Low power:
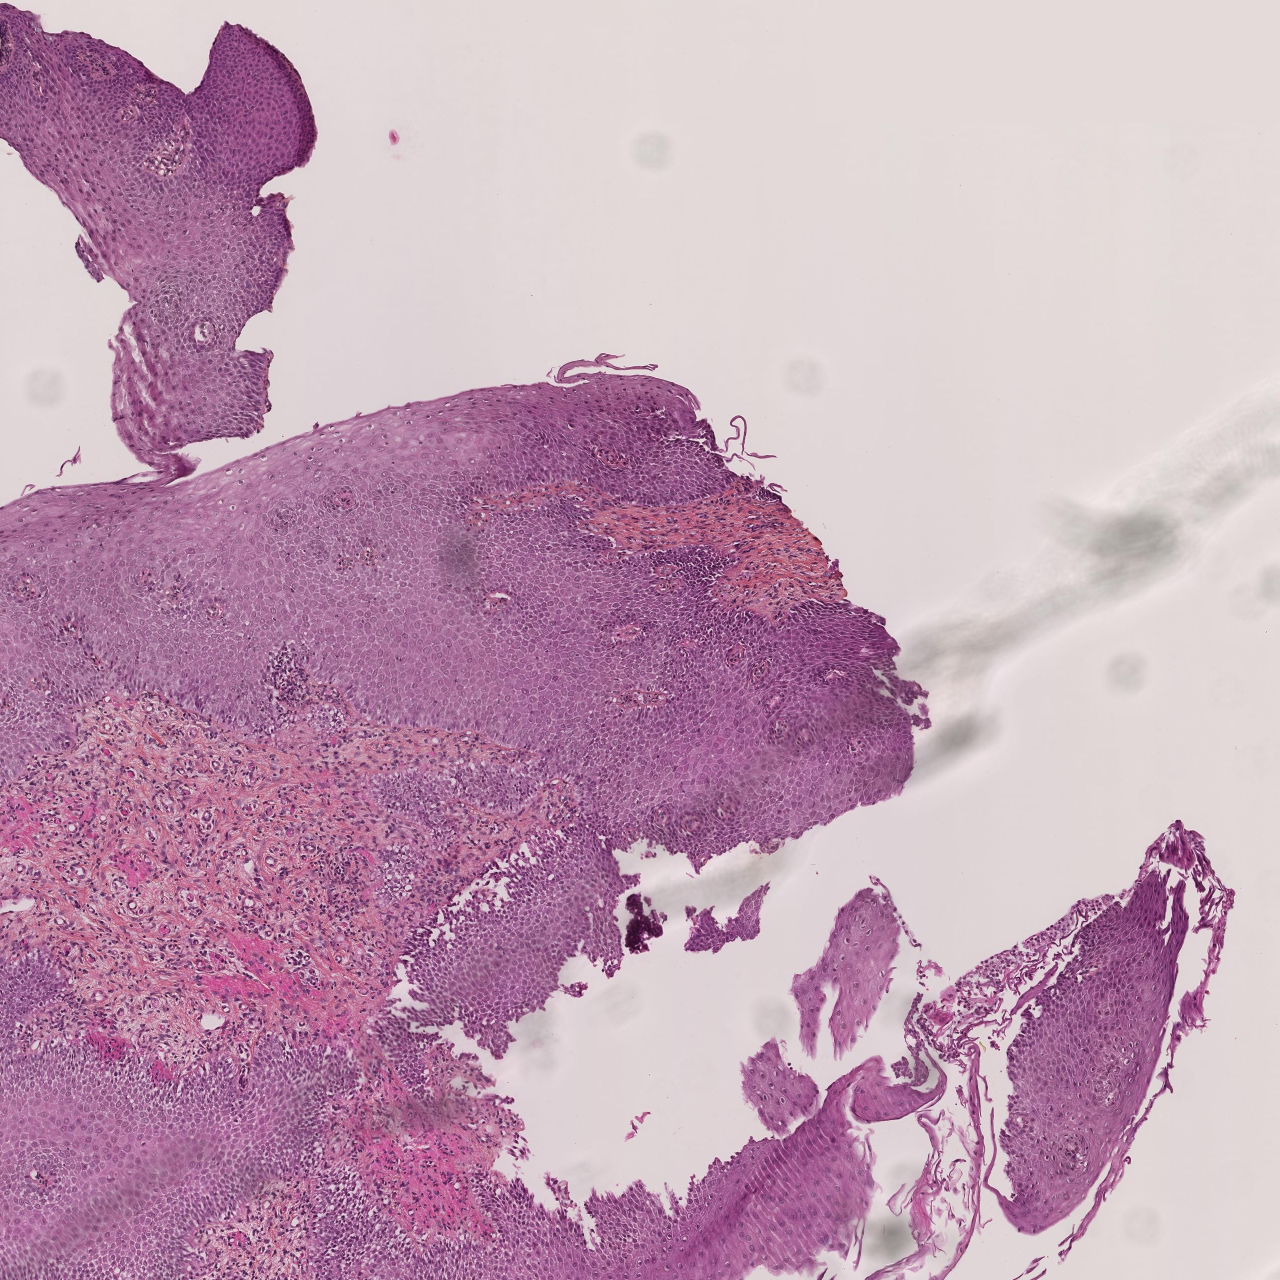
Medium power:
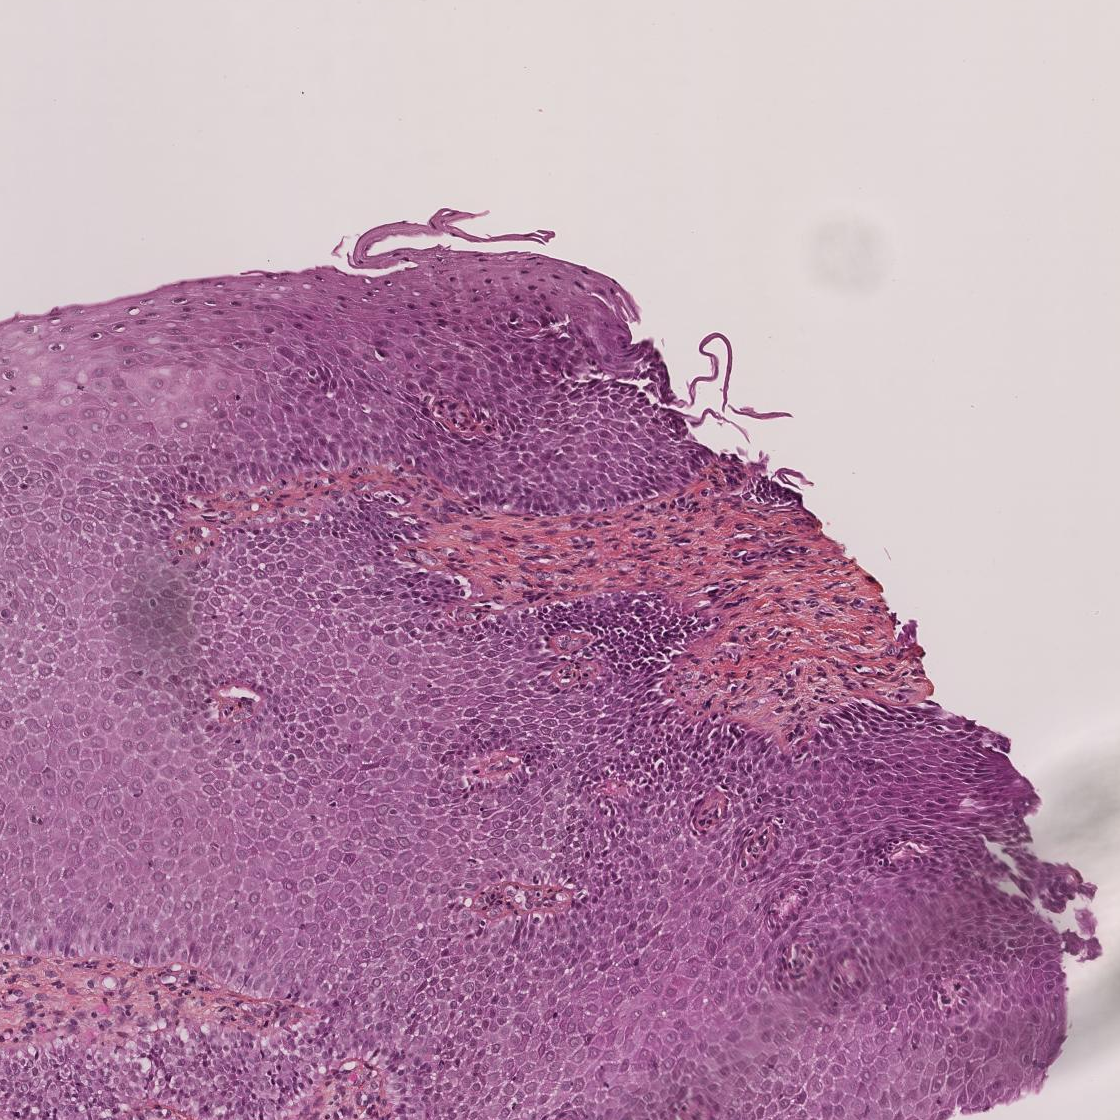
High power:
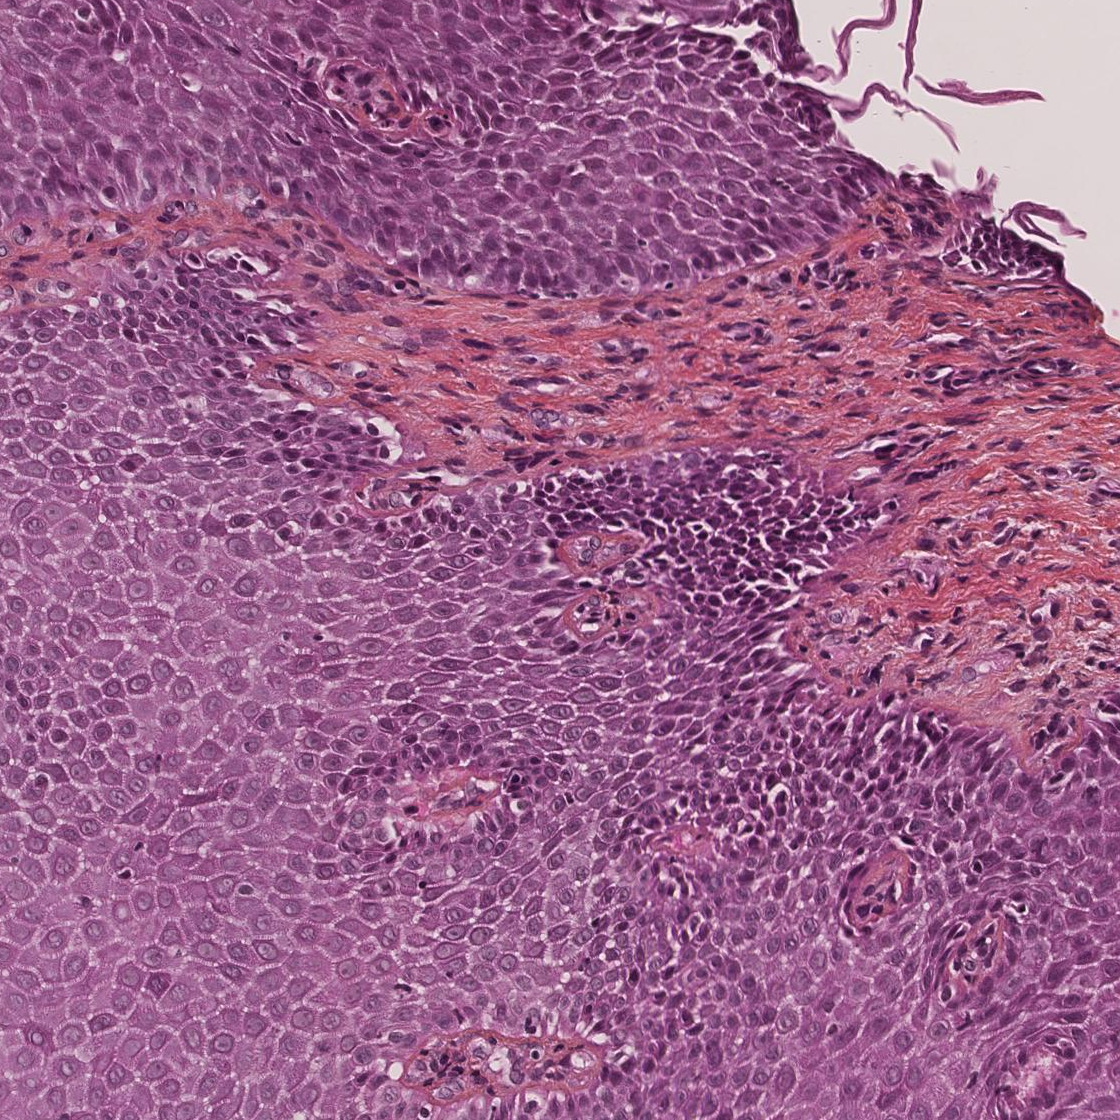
Biopsy of the uterine cervix.
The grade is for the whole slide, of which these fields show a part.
Slide grade: HSIL (high-grade squamous intraepithelial lesion).